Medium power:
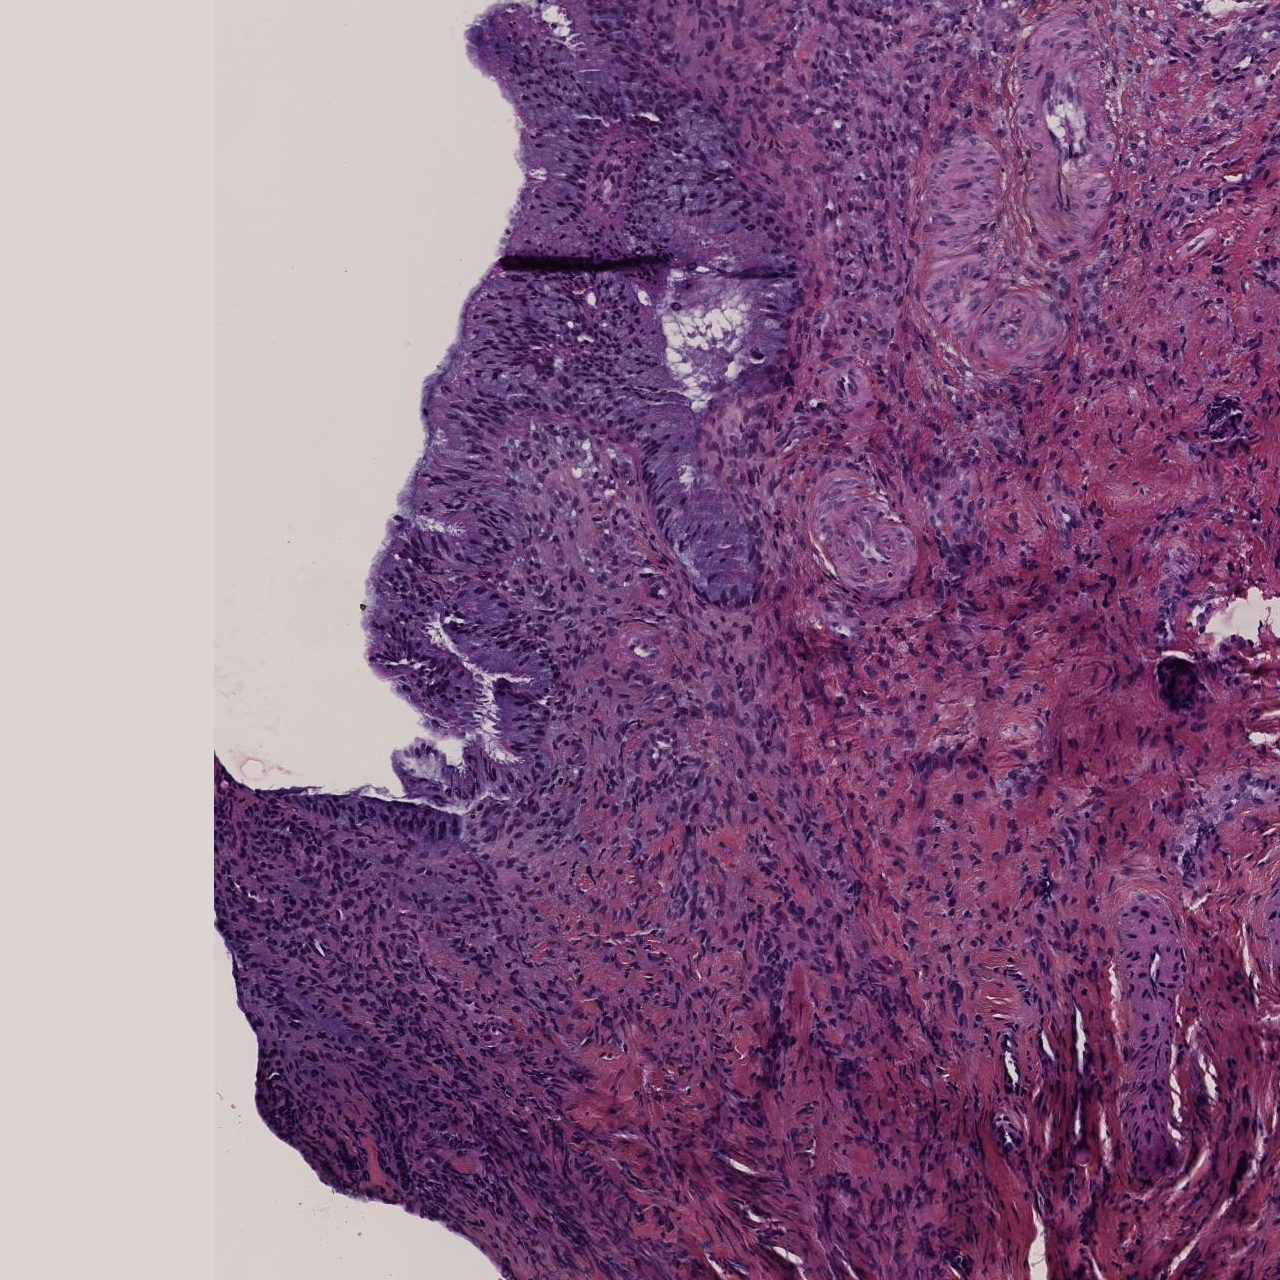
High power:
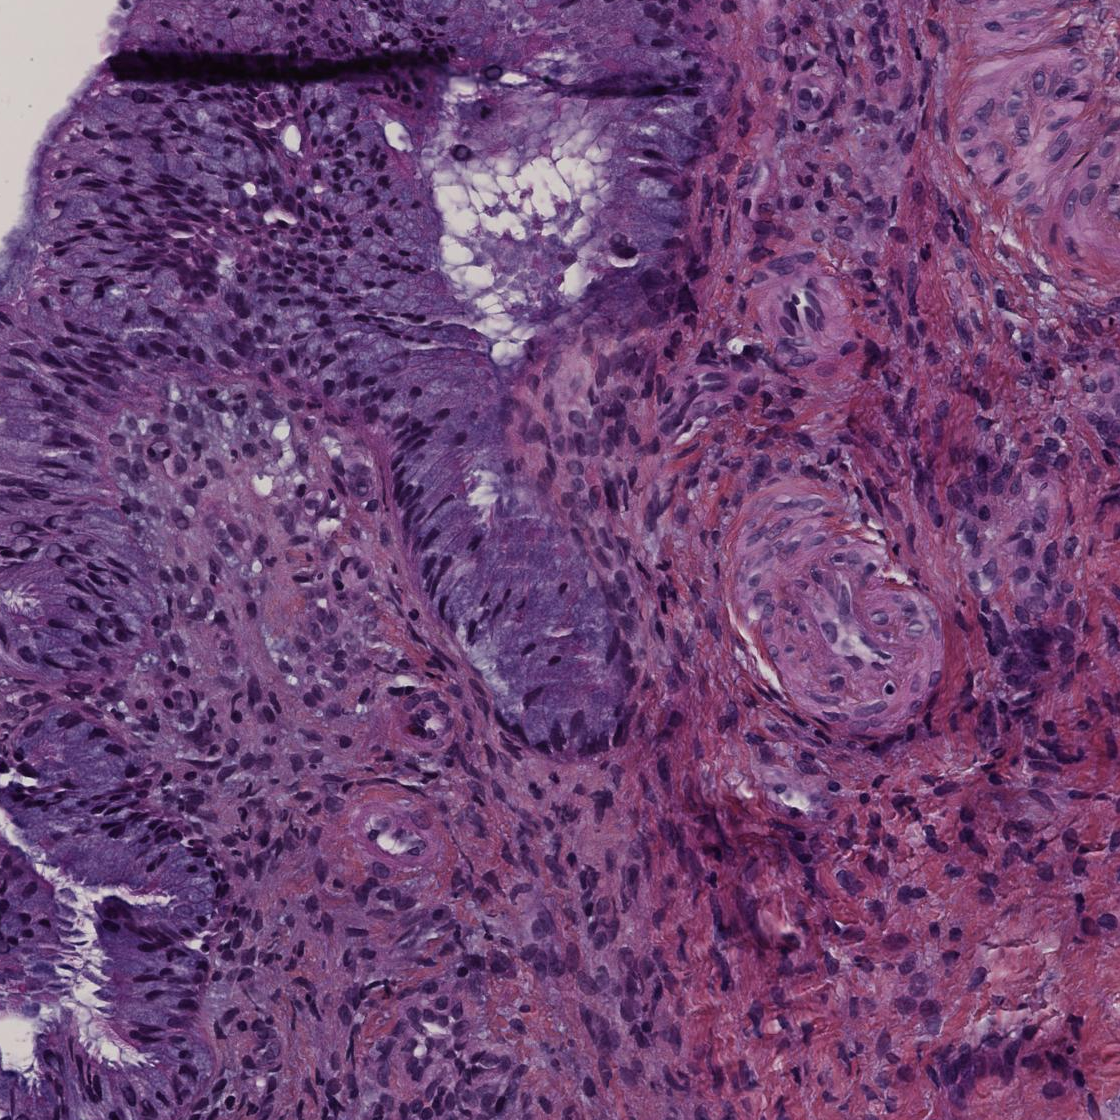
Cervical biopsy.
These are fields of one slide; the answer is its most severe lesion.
Most severe finding on the slide: benign.